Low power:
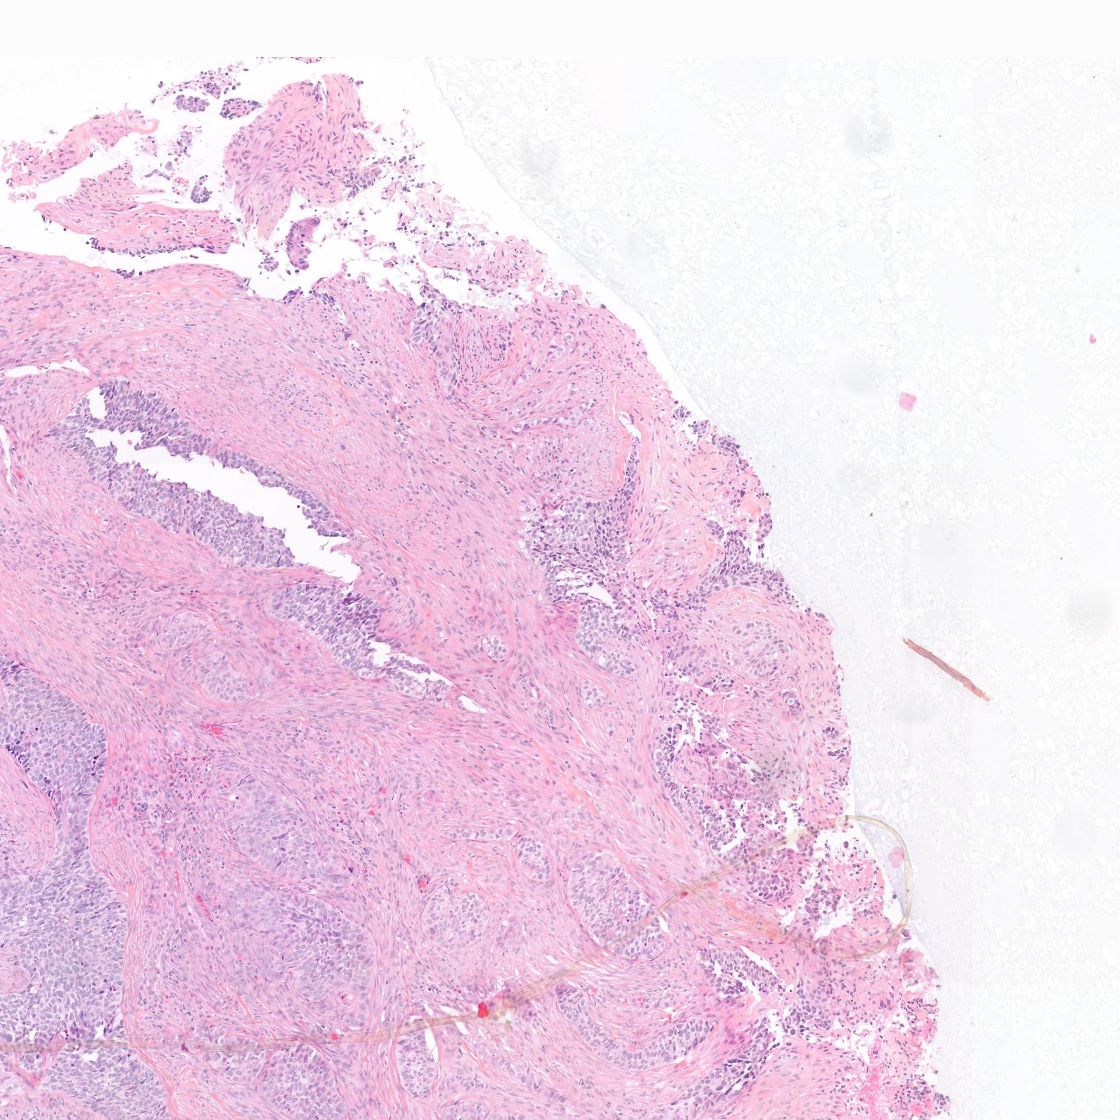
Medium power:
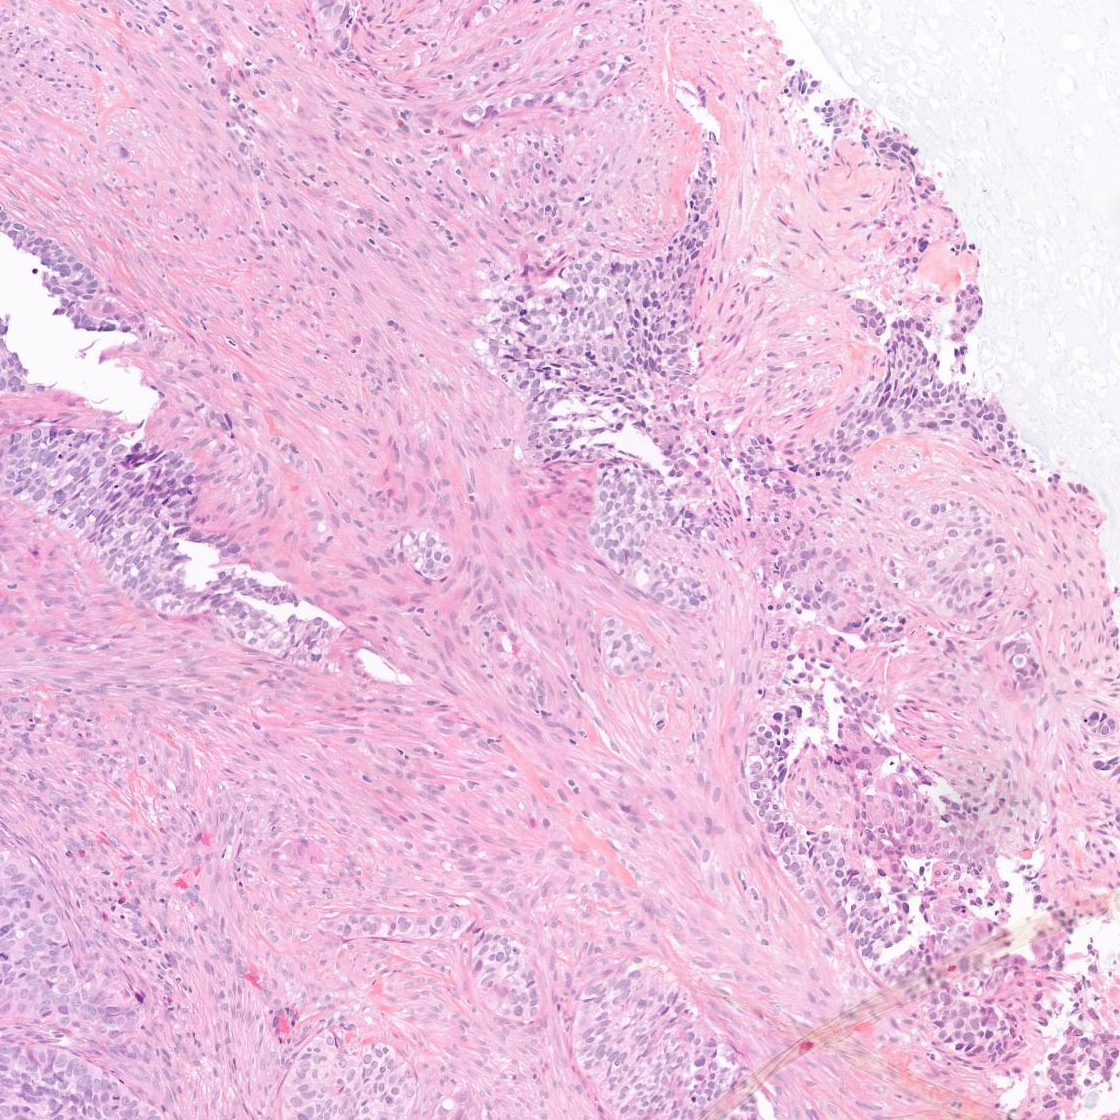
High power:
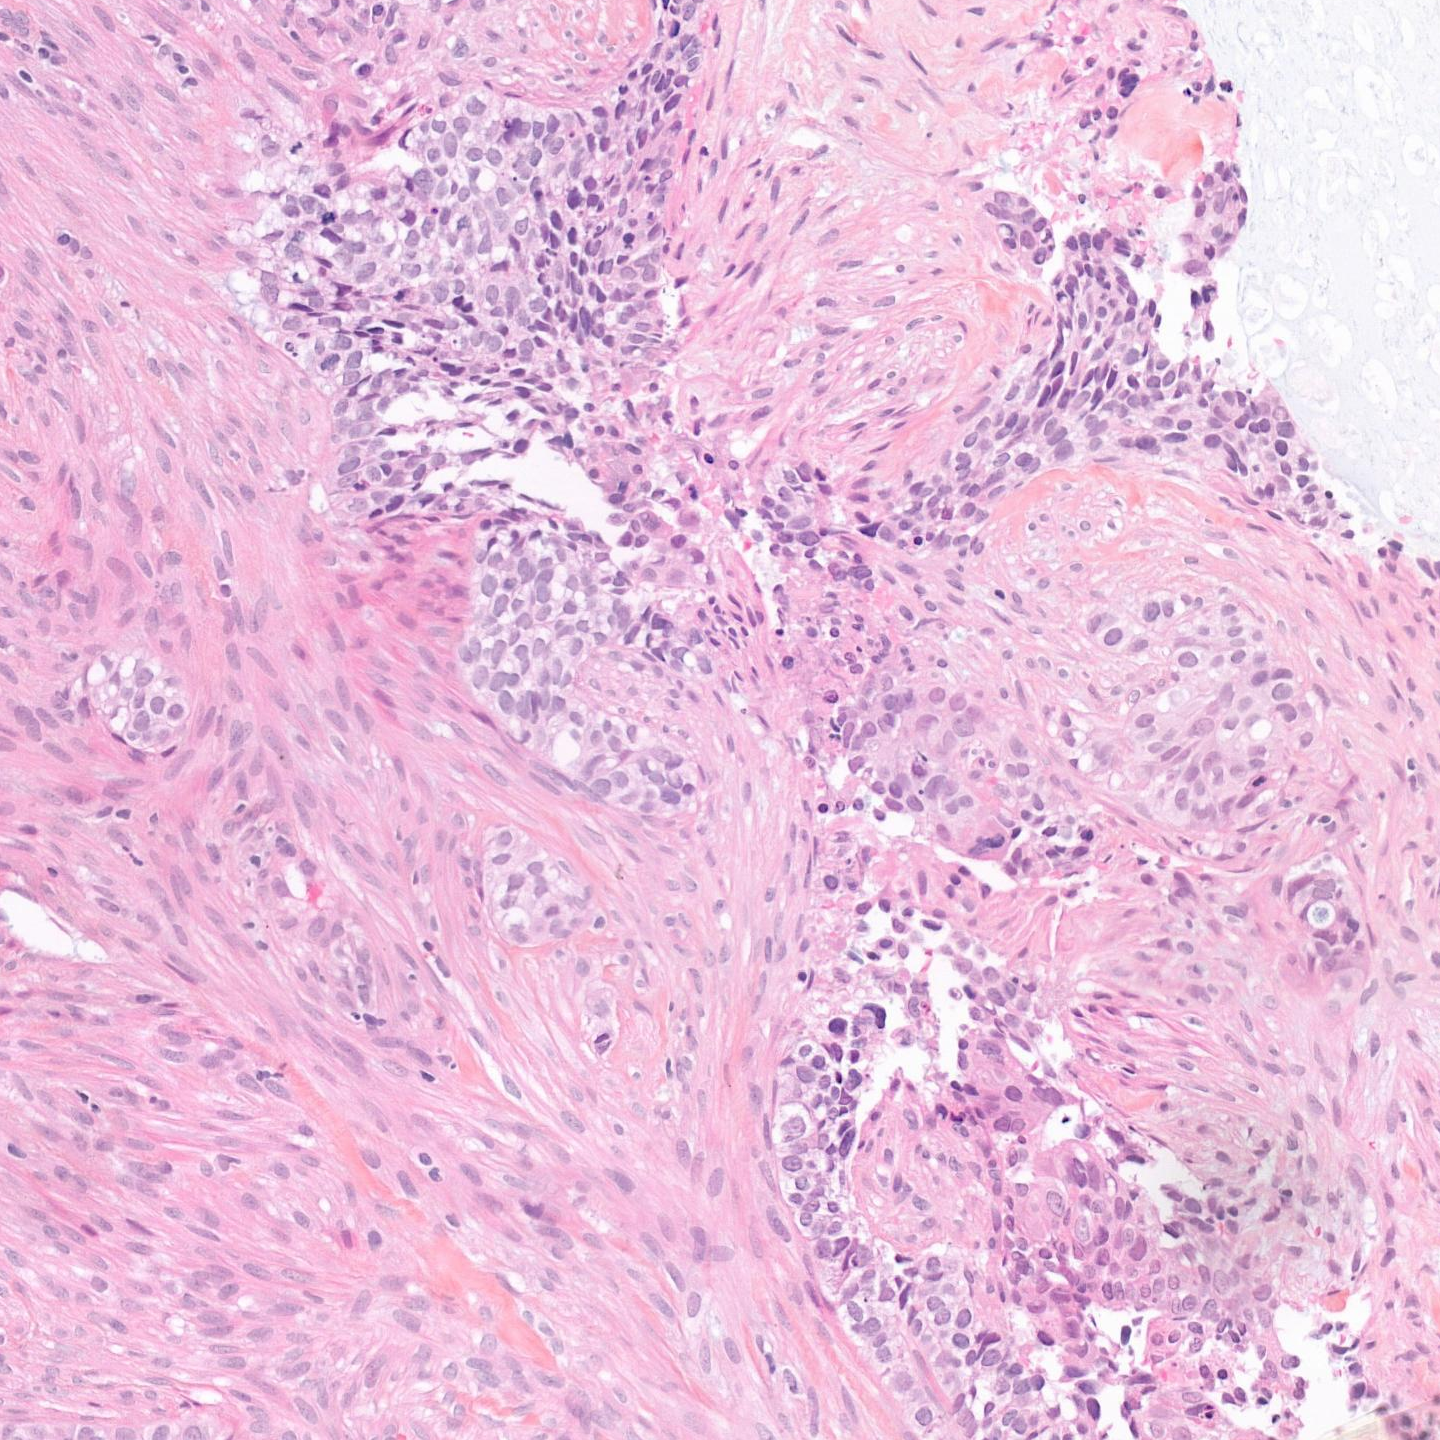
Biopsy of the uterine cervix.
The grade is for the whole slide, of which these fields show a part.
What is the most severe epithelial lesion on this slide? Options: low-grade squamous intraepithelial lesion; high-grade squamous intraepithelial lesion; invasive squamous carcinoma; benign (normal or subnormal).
Invasive squamous carcinoma.